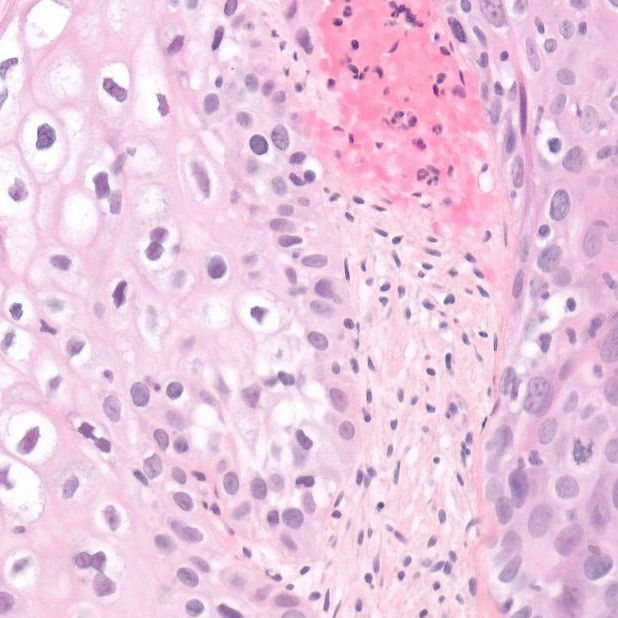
Biopsy of the uterine cervix.
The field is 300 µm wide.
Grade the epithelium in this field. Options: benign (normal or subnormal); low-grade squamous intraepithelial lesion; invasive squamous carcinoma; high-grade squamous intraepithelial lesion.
Low-grade squamous intraepithelial lesion.